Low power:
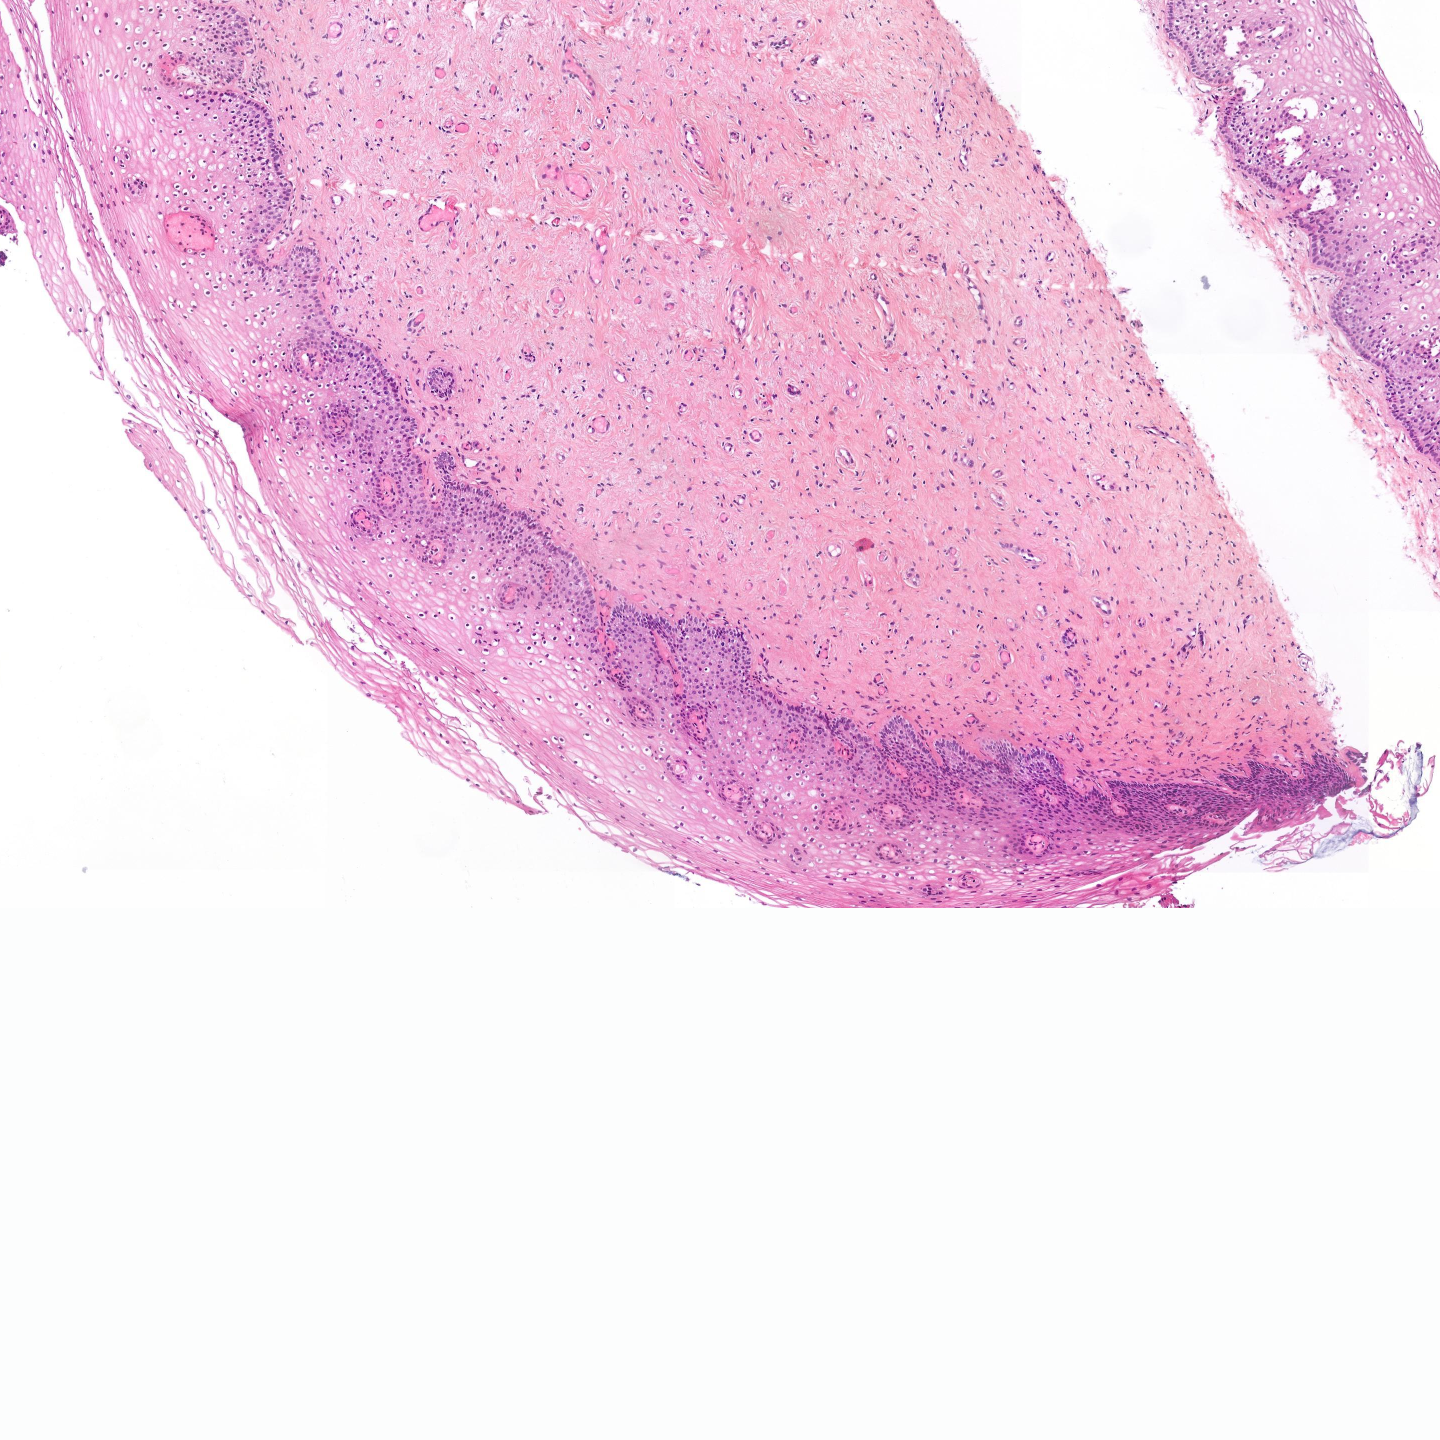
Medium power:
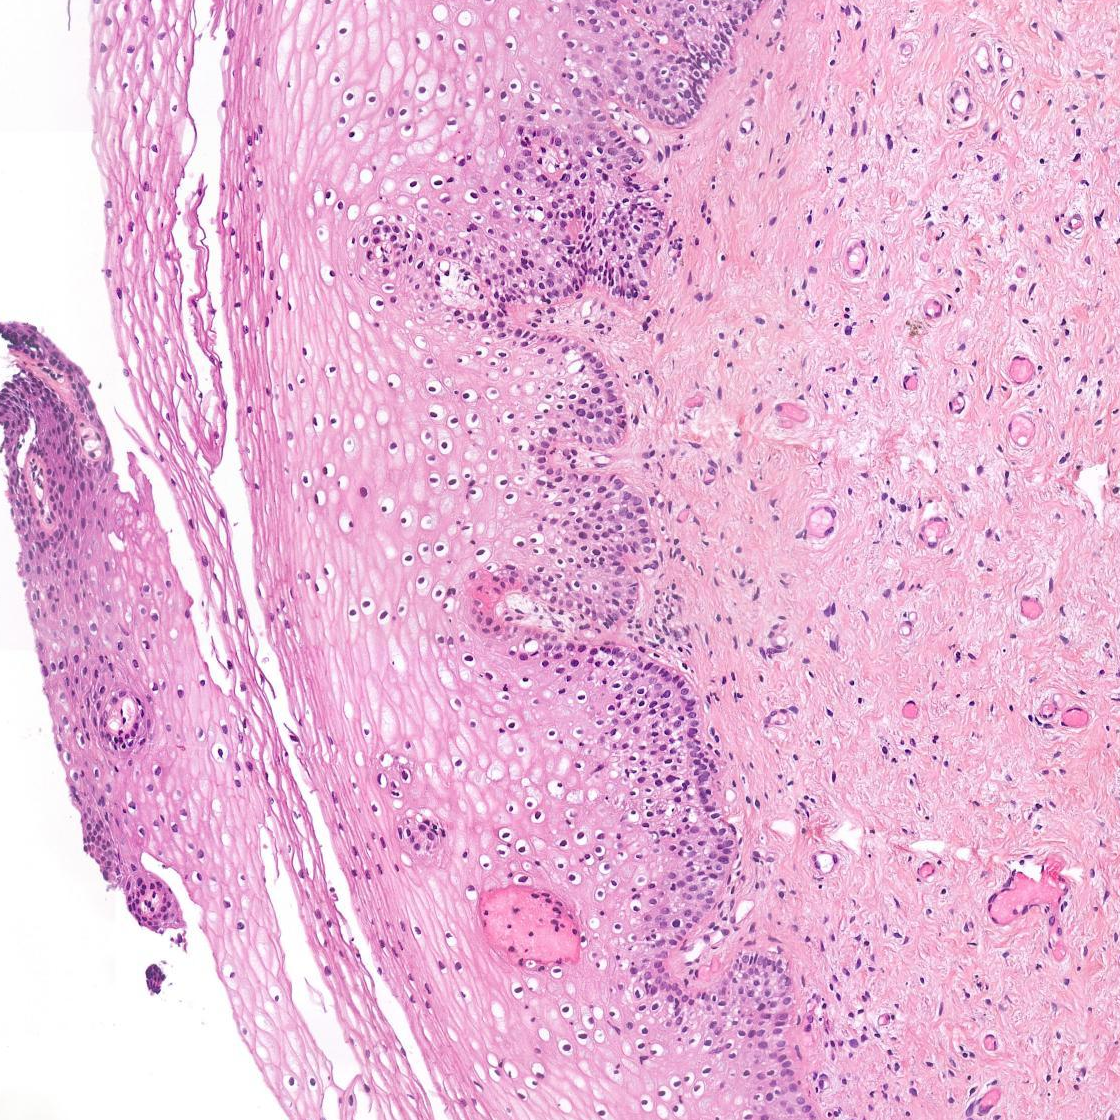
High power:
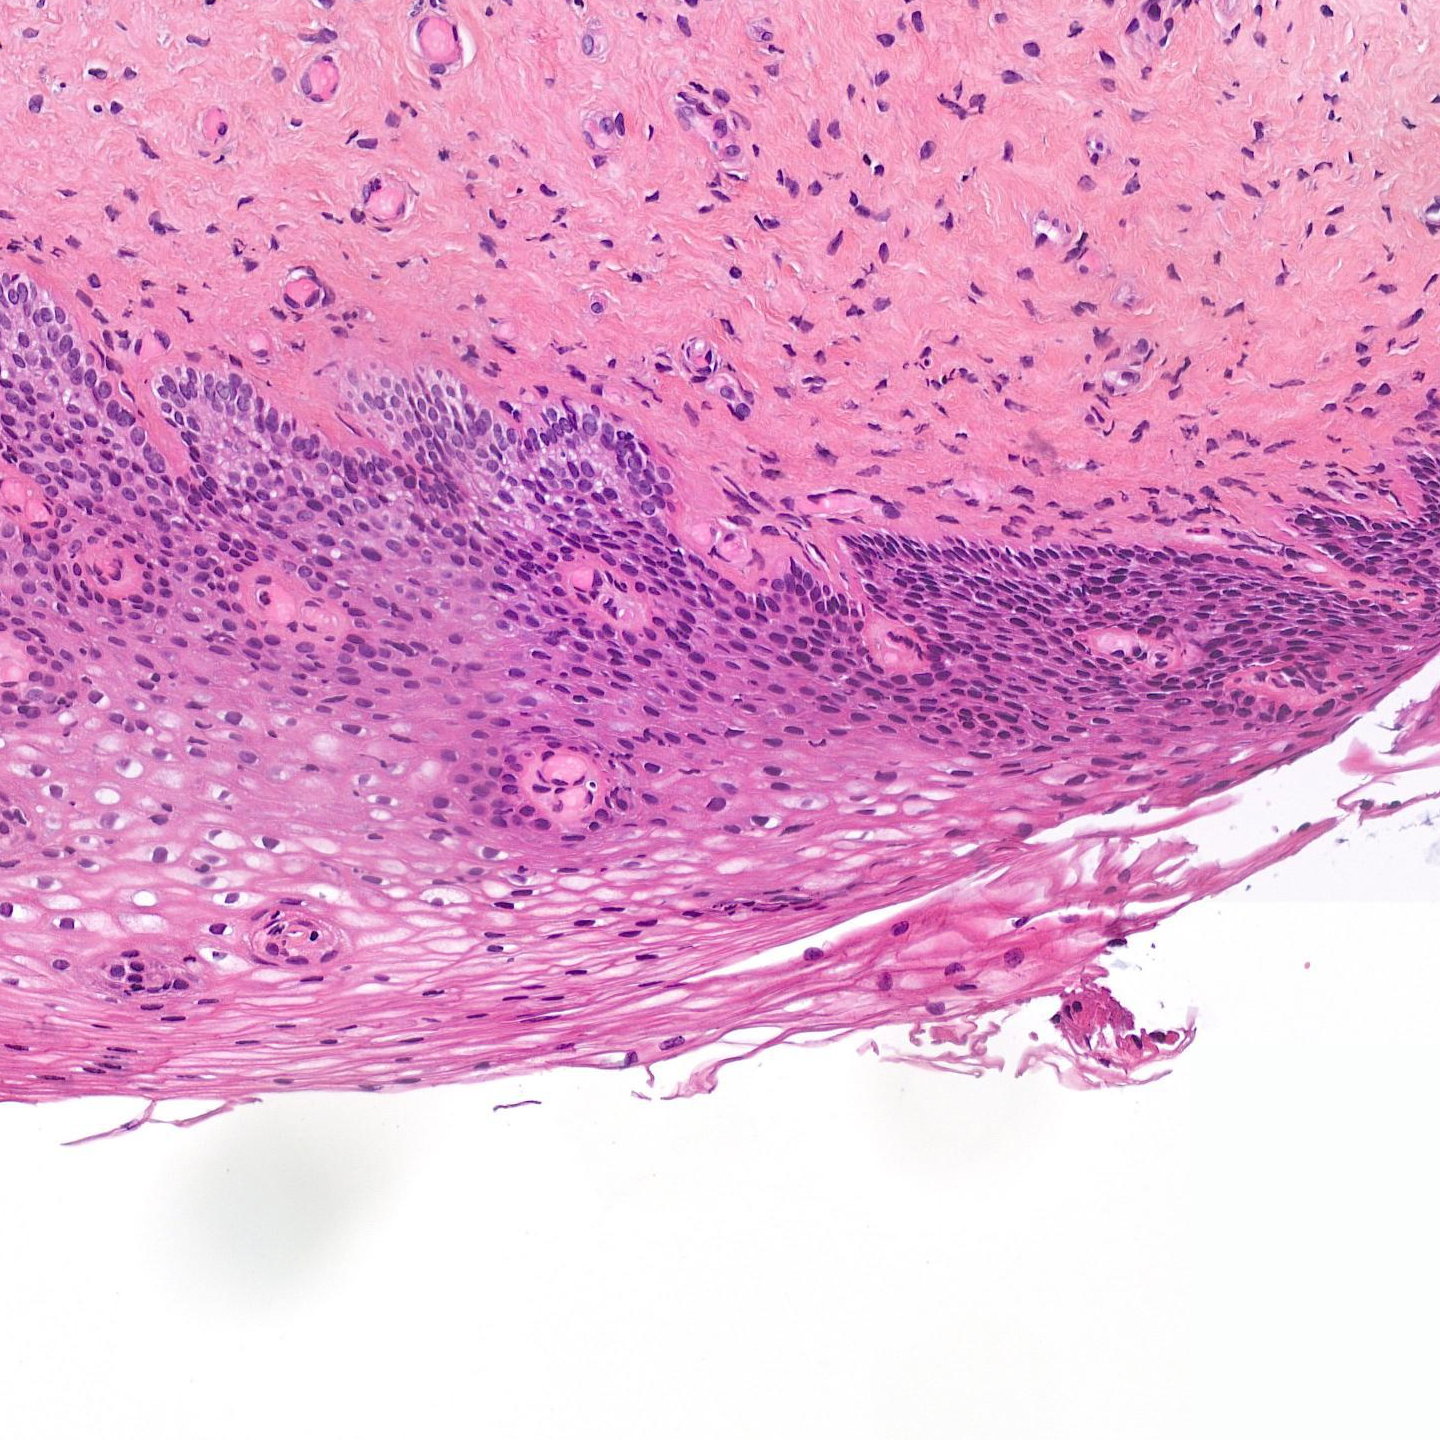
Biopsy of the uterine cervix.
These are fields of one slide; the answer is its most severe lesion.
Slide grade: benign.